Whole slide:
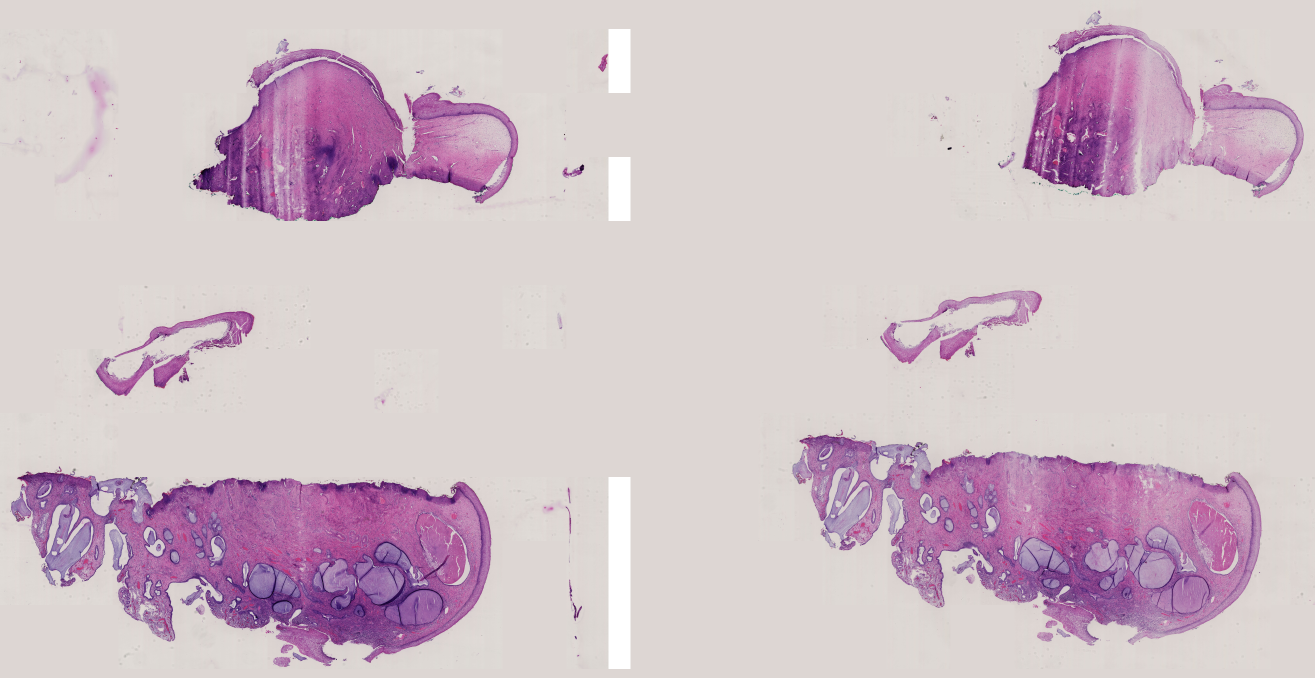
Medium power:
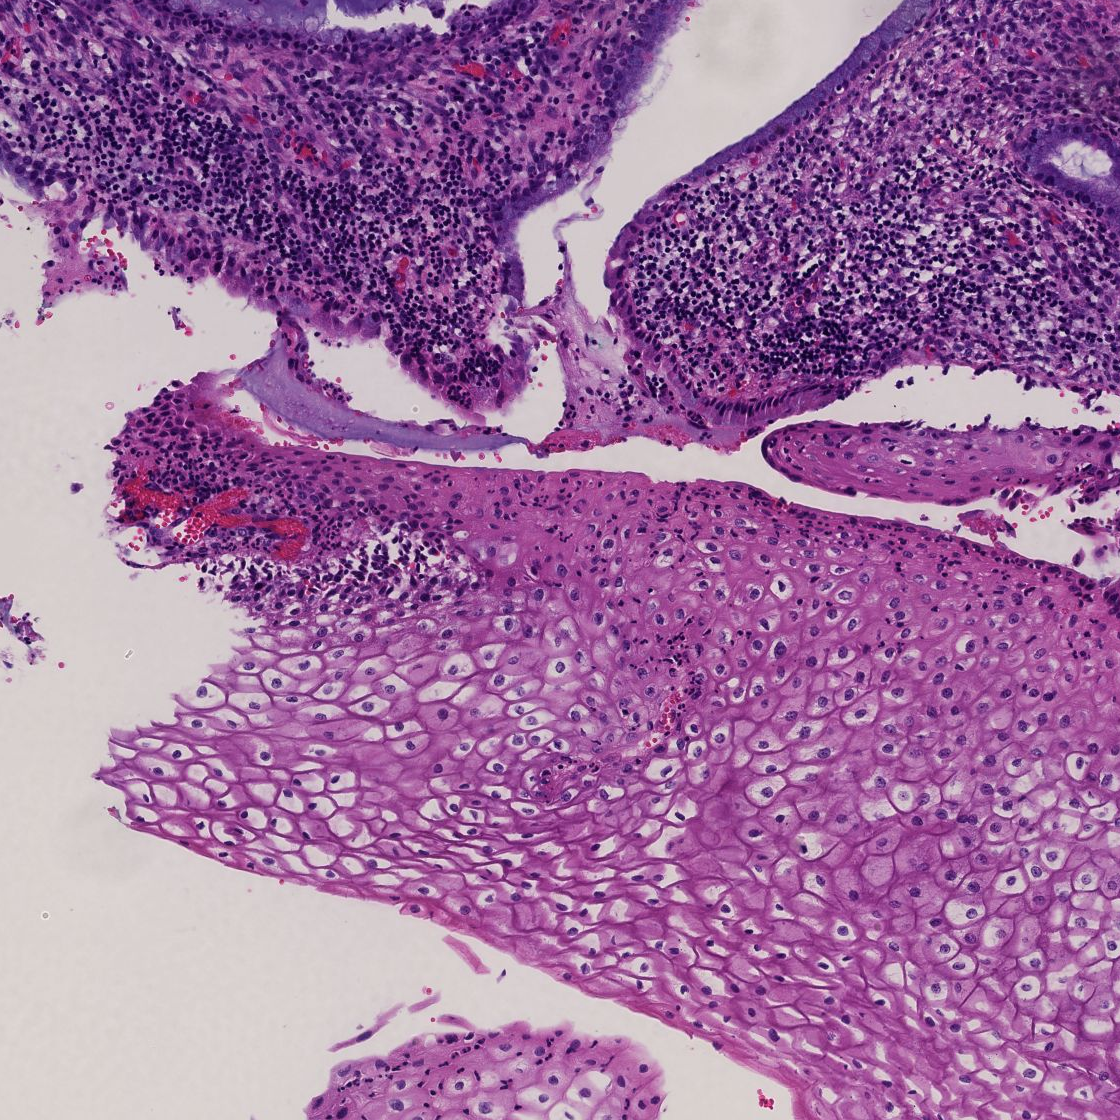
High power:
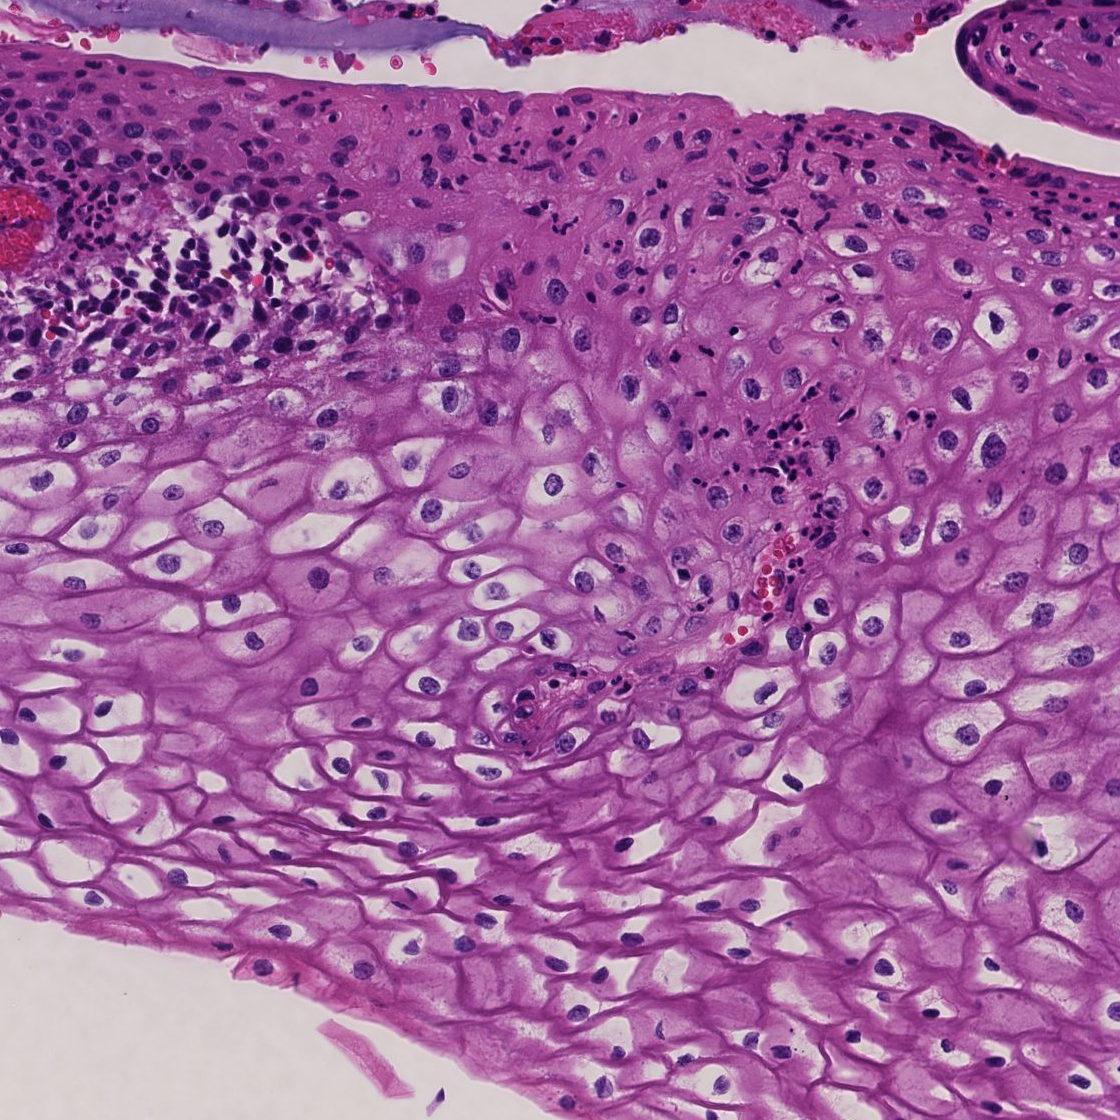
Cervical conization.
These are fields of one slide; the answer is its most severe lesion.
Low-grade squamous intraepithelial lesion.